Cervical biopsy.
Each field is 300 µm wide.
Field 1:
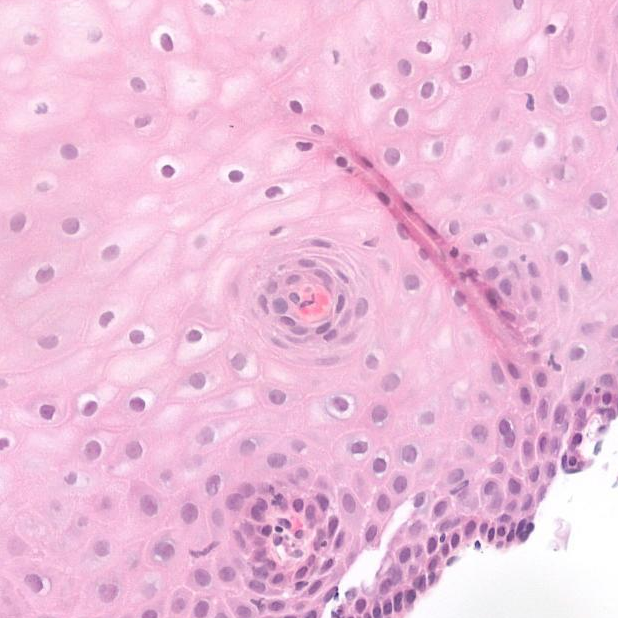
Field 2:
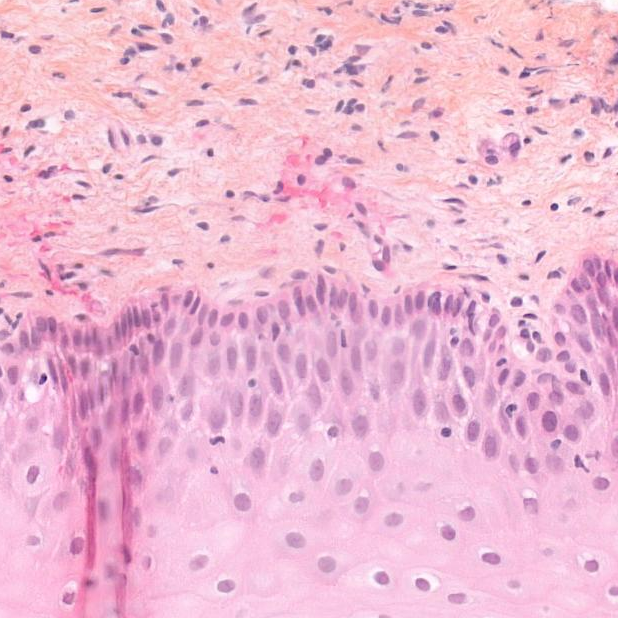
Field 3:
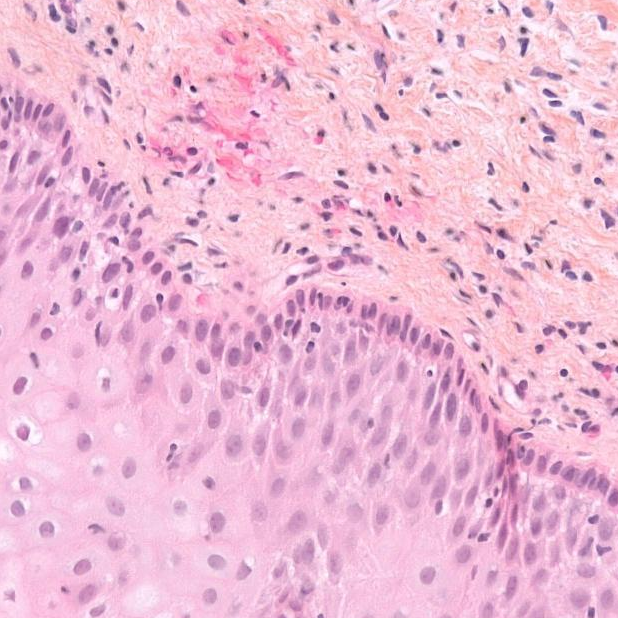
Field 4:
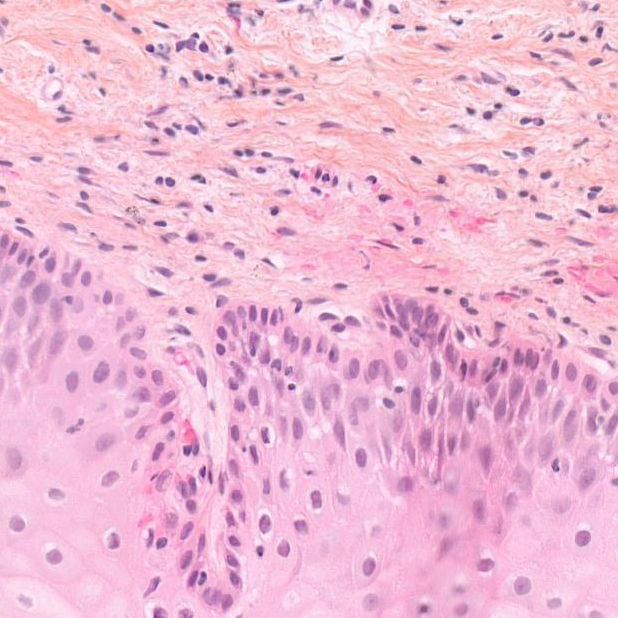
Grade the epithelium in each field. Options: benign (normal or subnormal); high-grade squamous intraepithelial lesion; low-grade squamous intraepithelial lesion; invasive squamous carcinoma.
Field 1: benign (normal or subnormal).
Field 2: benign (normal or subnormal).
Field 3: benign (normal or subnormal).
Field 4: benign (normal or subnormal).